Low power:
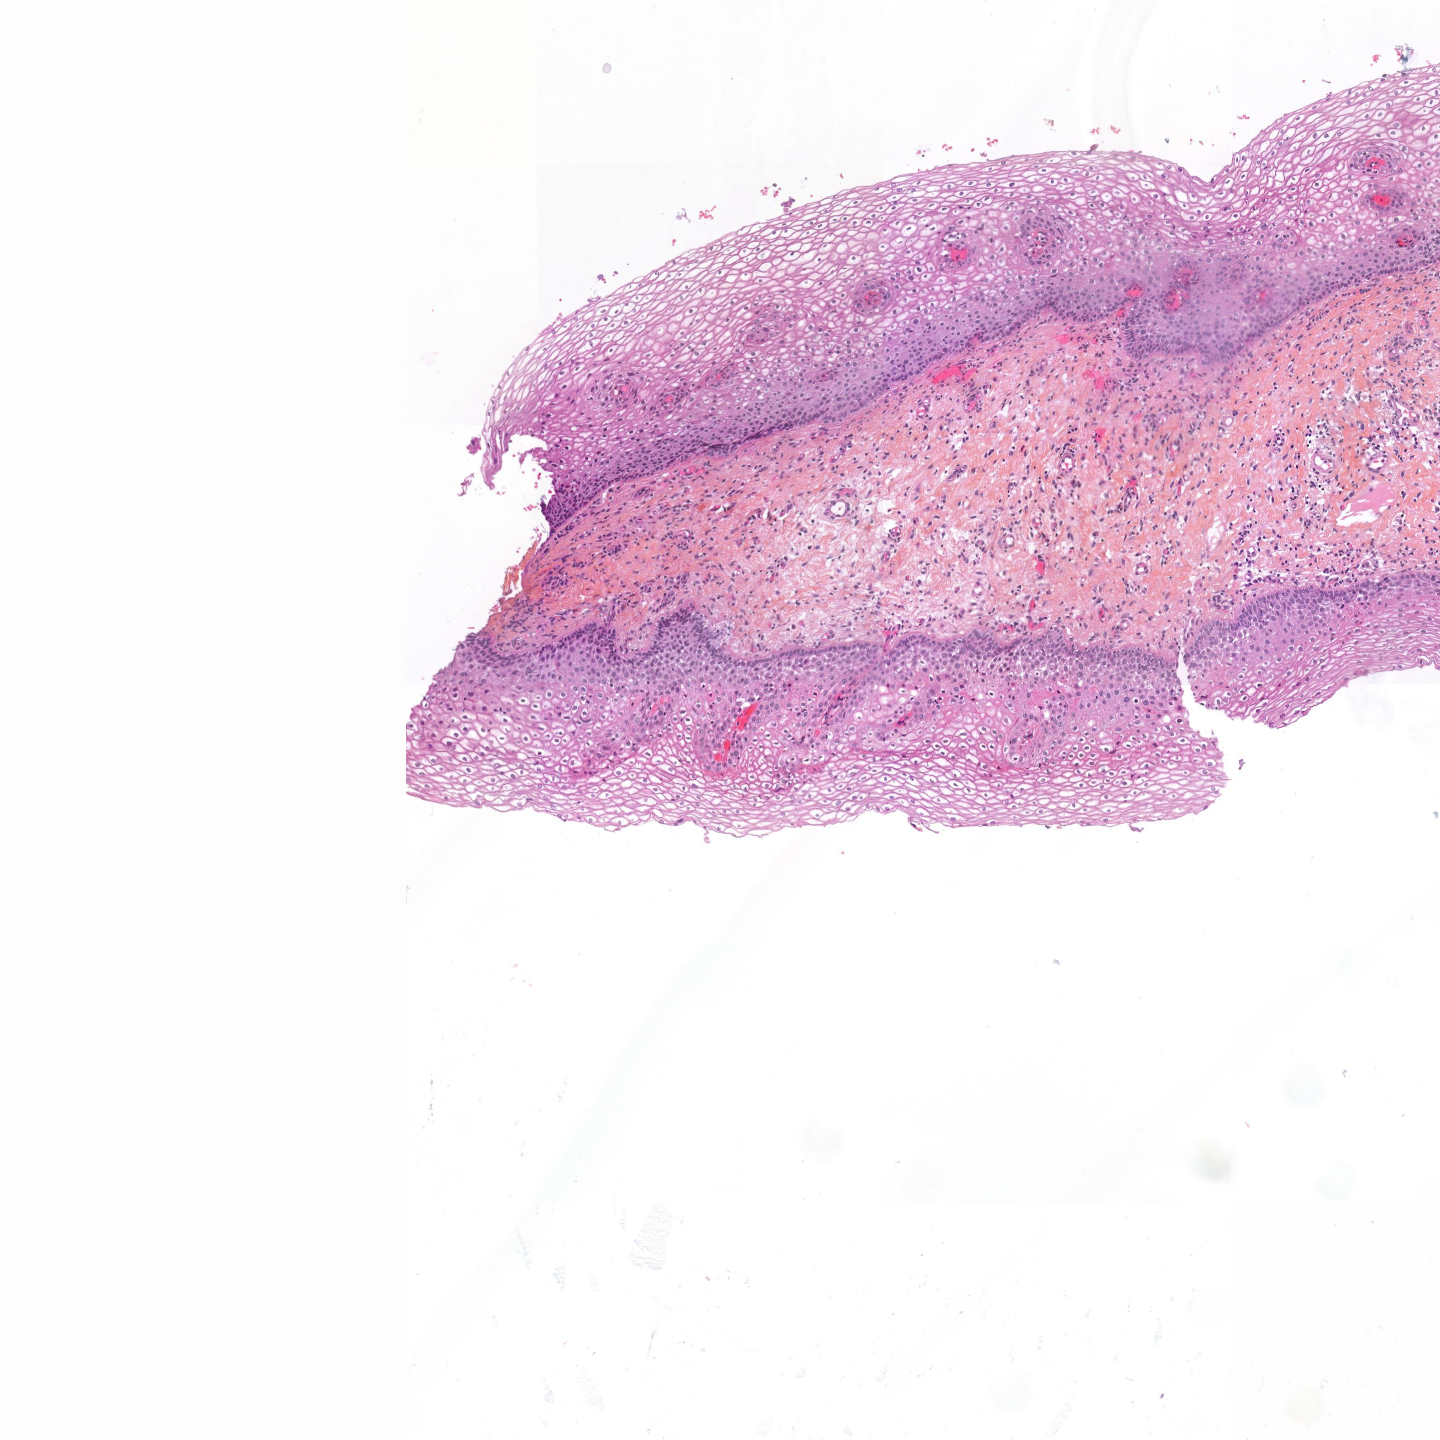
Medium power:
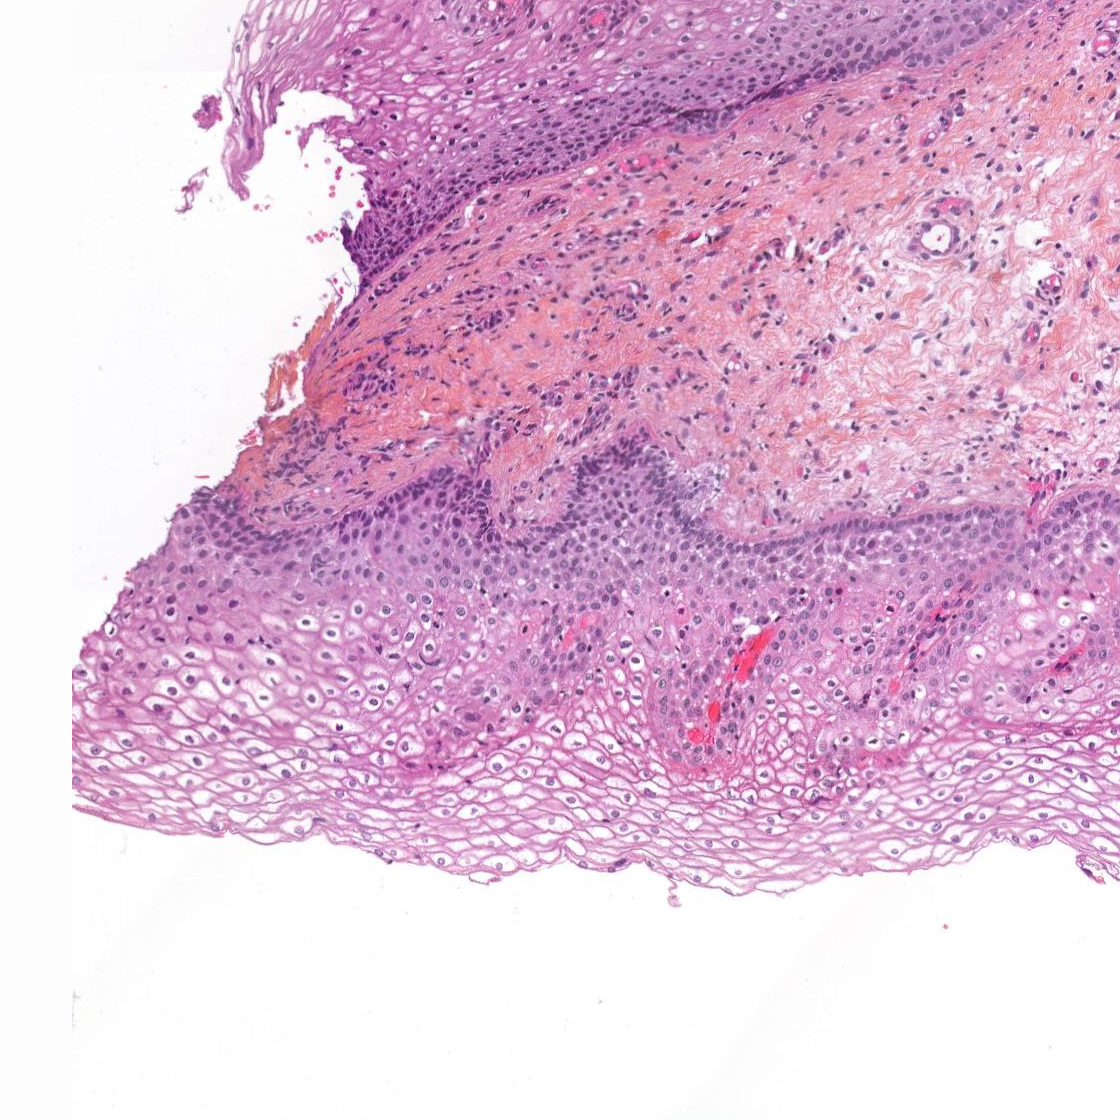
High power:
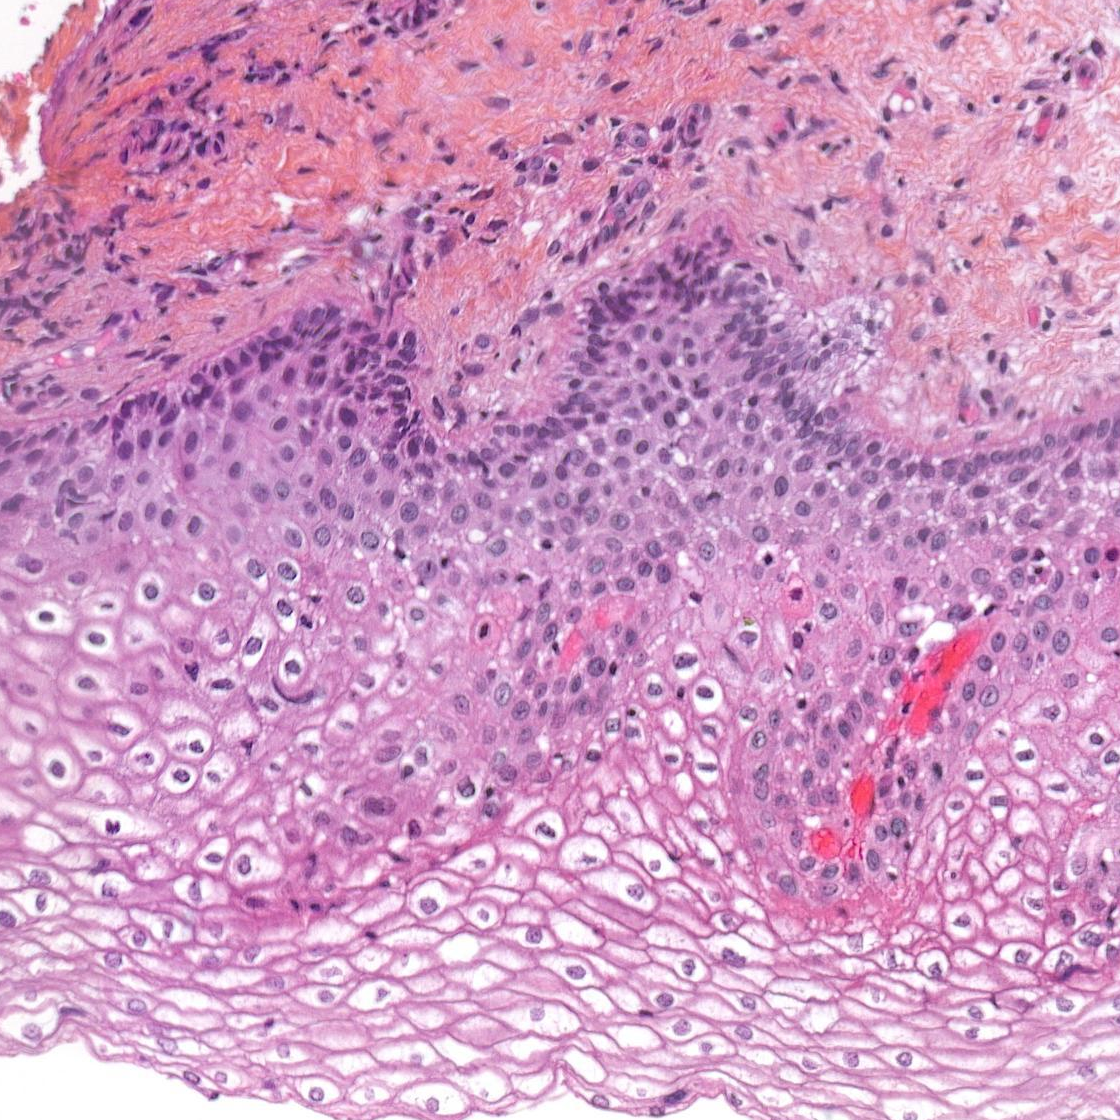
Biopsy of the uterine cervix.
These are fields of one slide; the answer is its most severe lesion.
Most severe finding on the slide: benign.